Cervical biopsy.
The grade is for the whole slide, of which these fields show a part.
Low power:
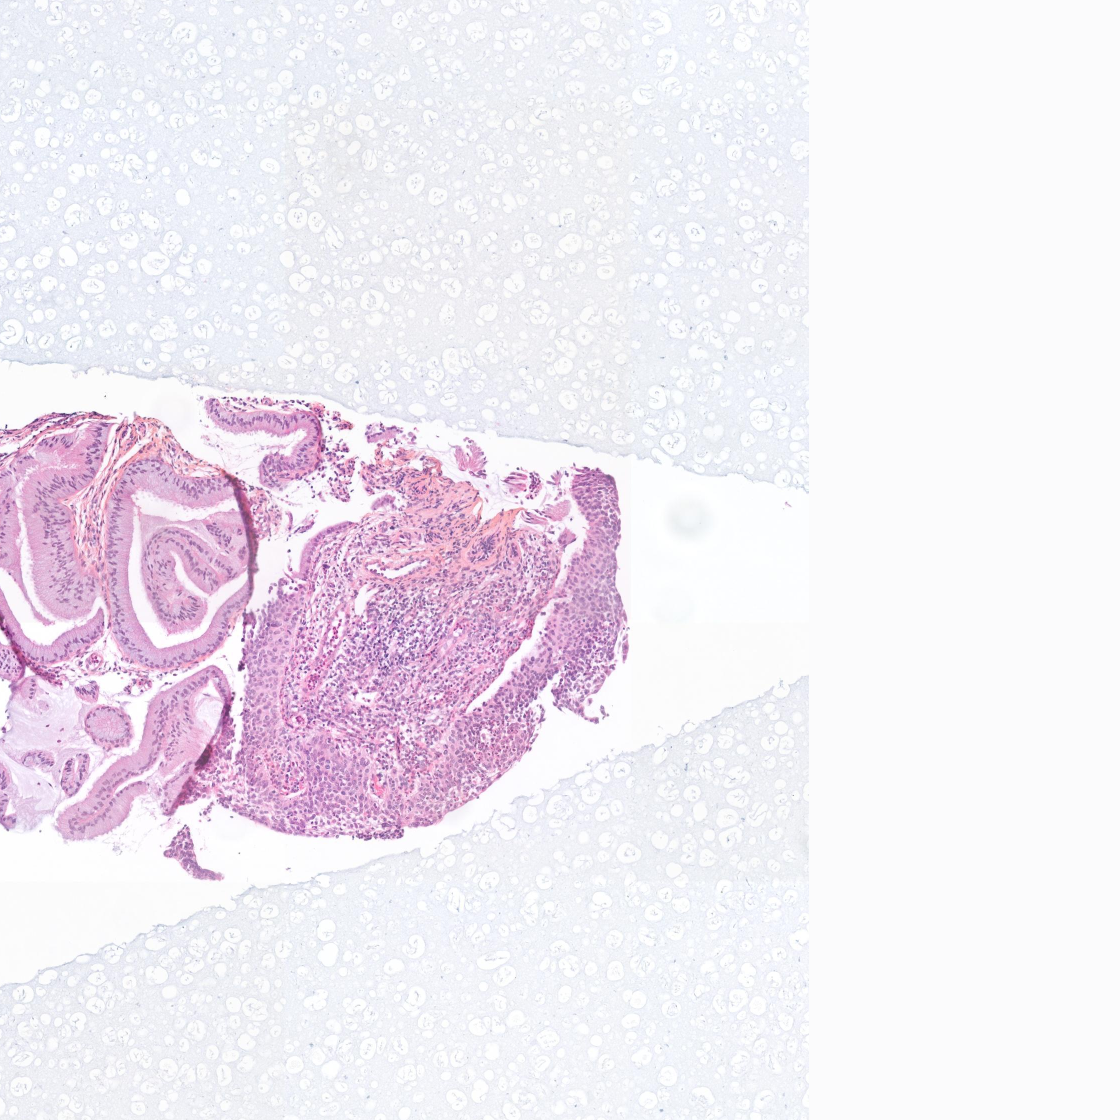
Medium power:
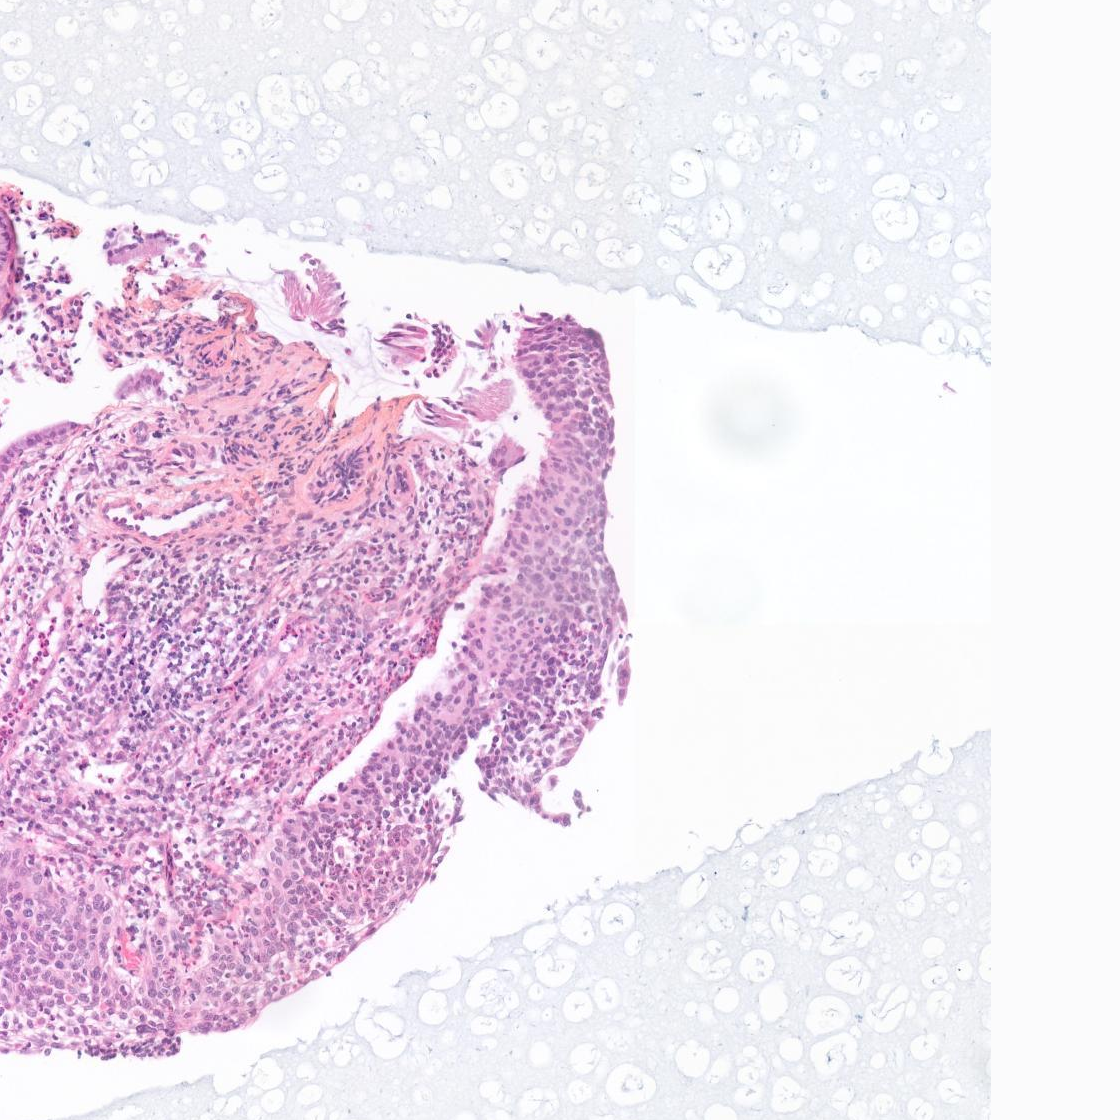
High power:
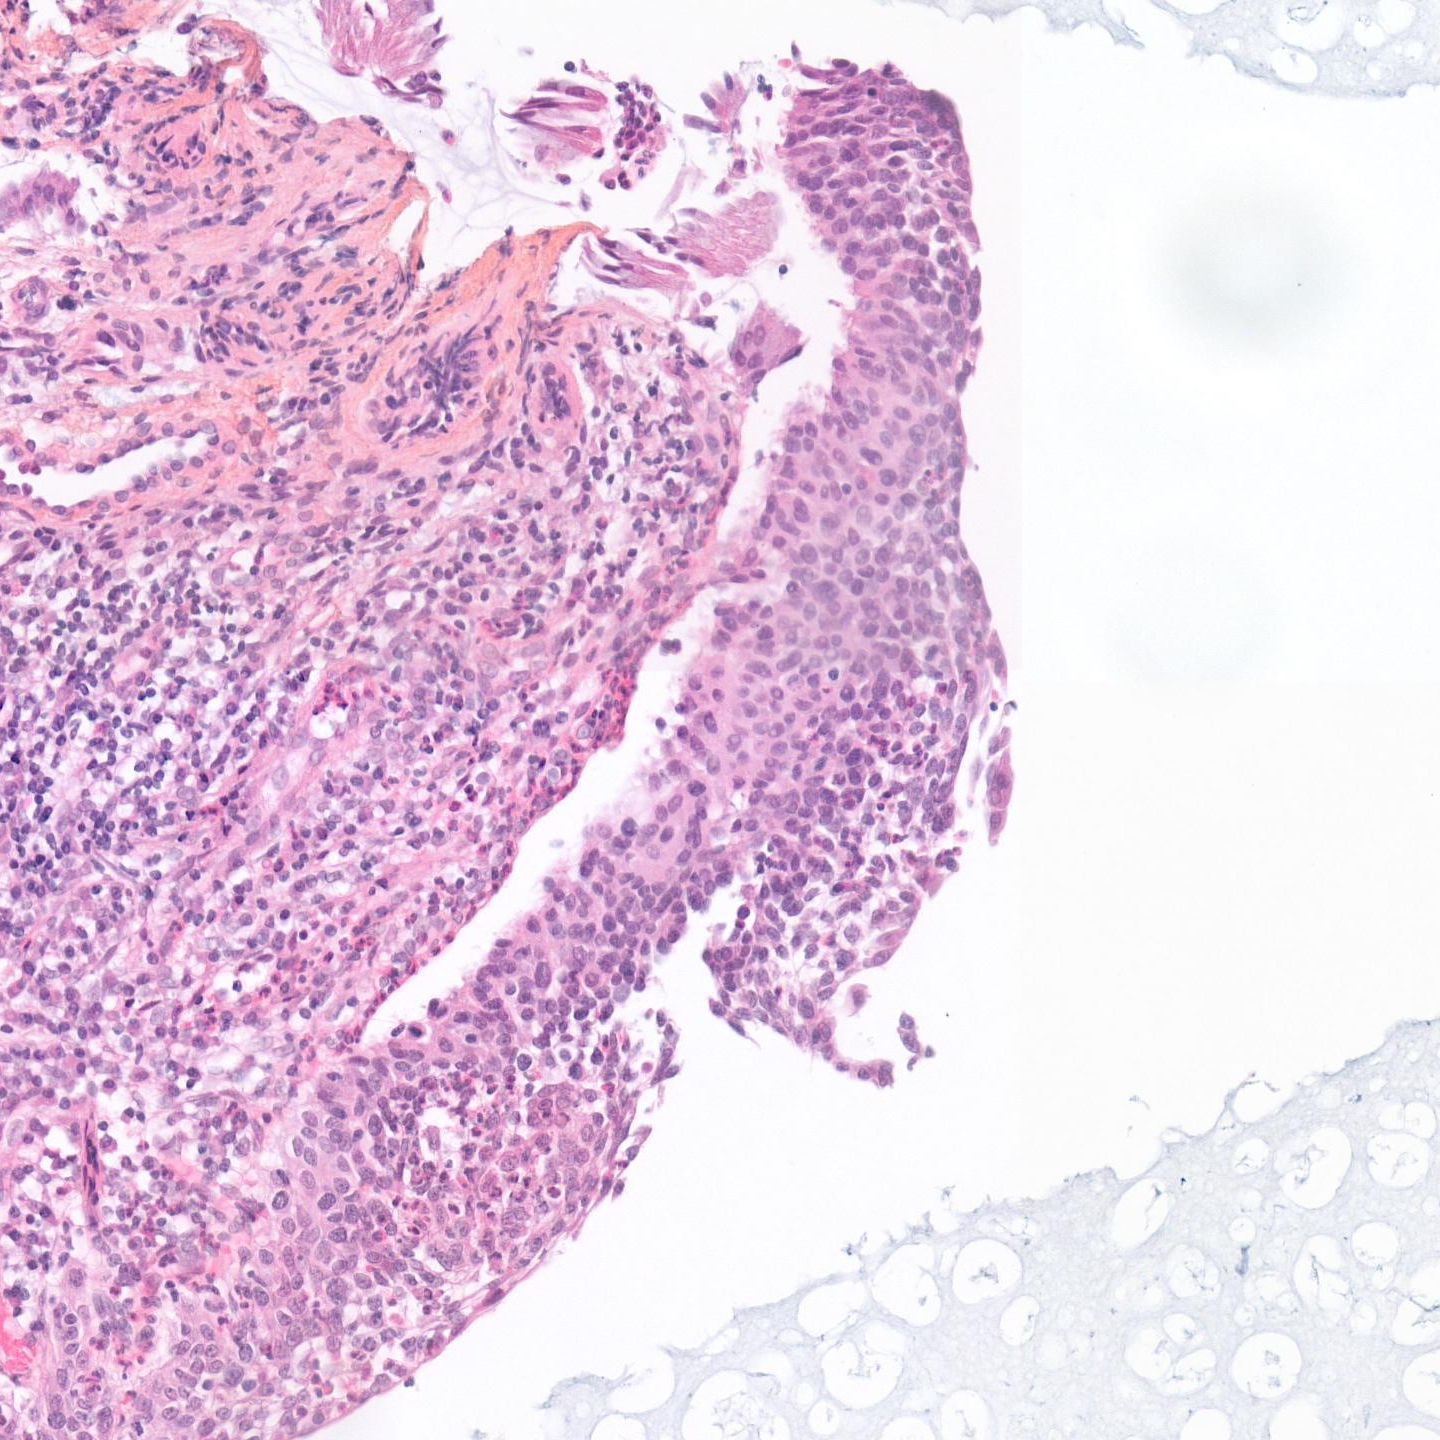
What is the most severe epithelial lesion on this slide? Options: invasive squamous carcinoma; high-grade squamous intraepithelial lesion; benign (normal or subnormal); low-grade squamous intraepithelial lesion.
High-grade squamous intraepithelial lesion.